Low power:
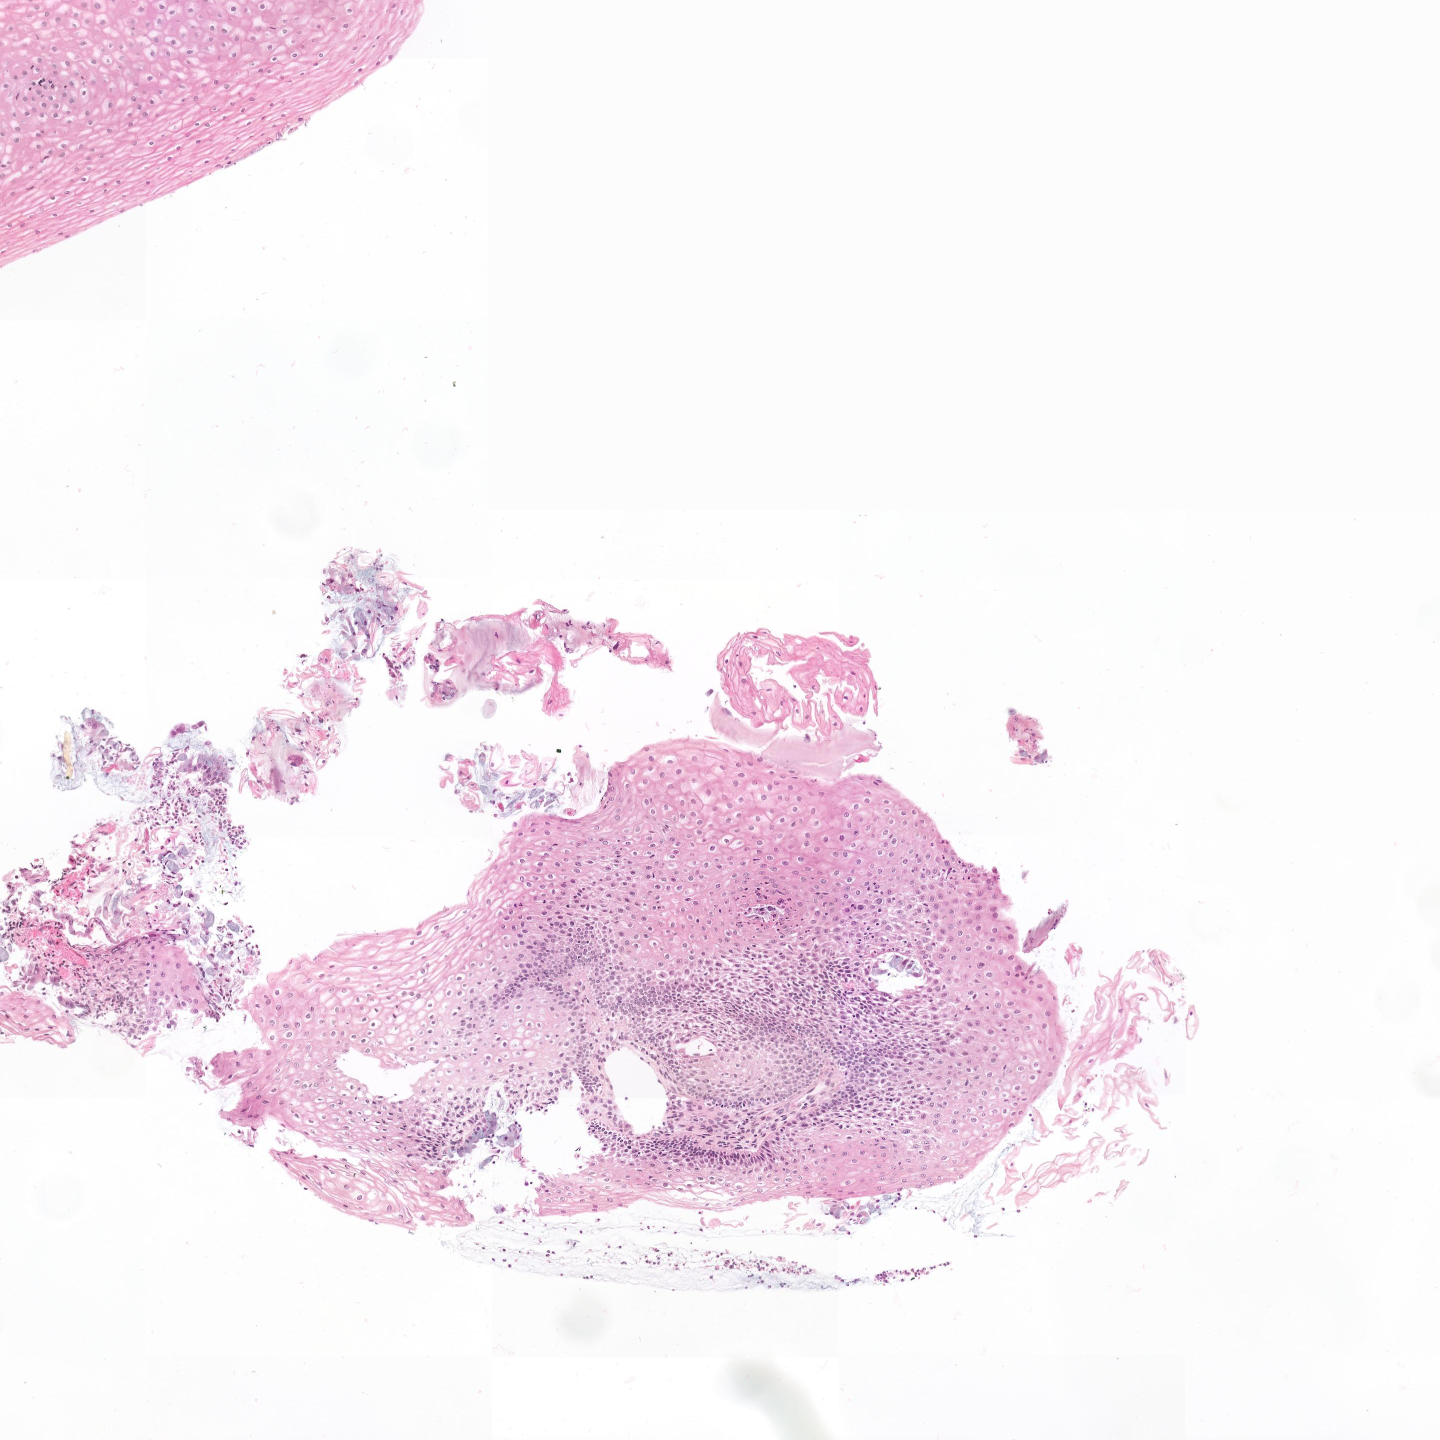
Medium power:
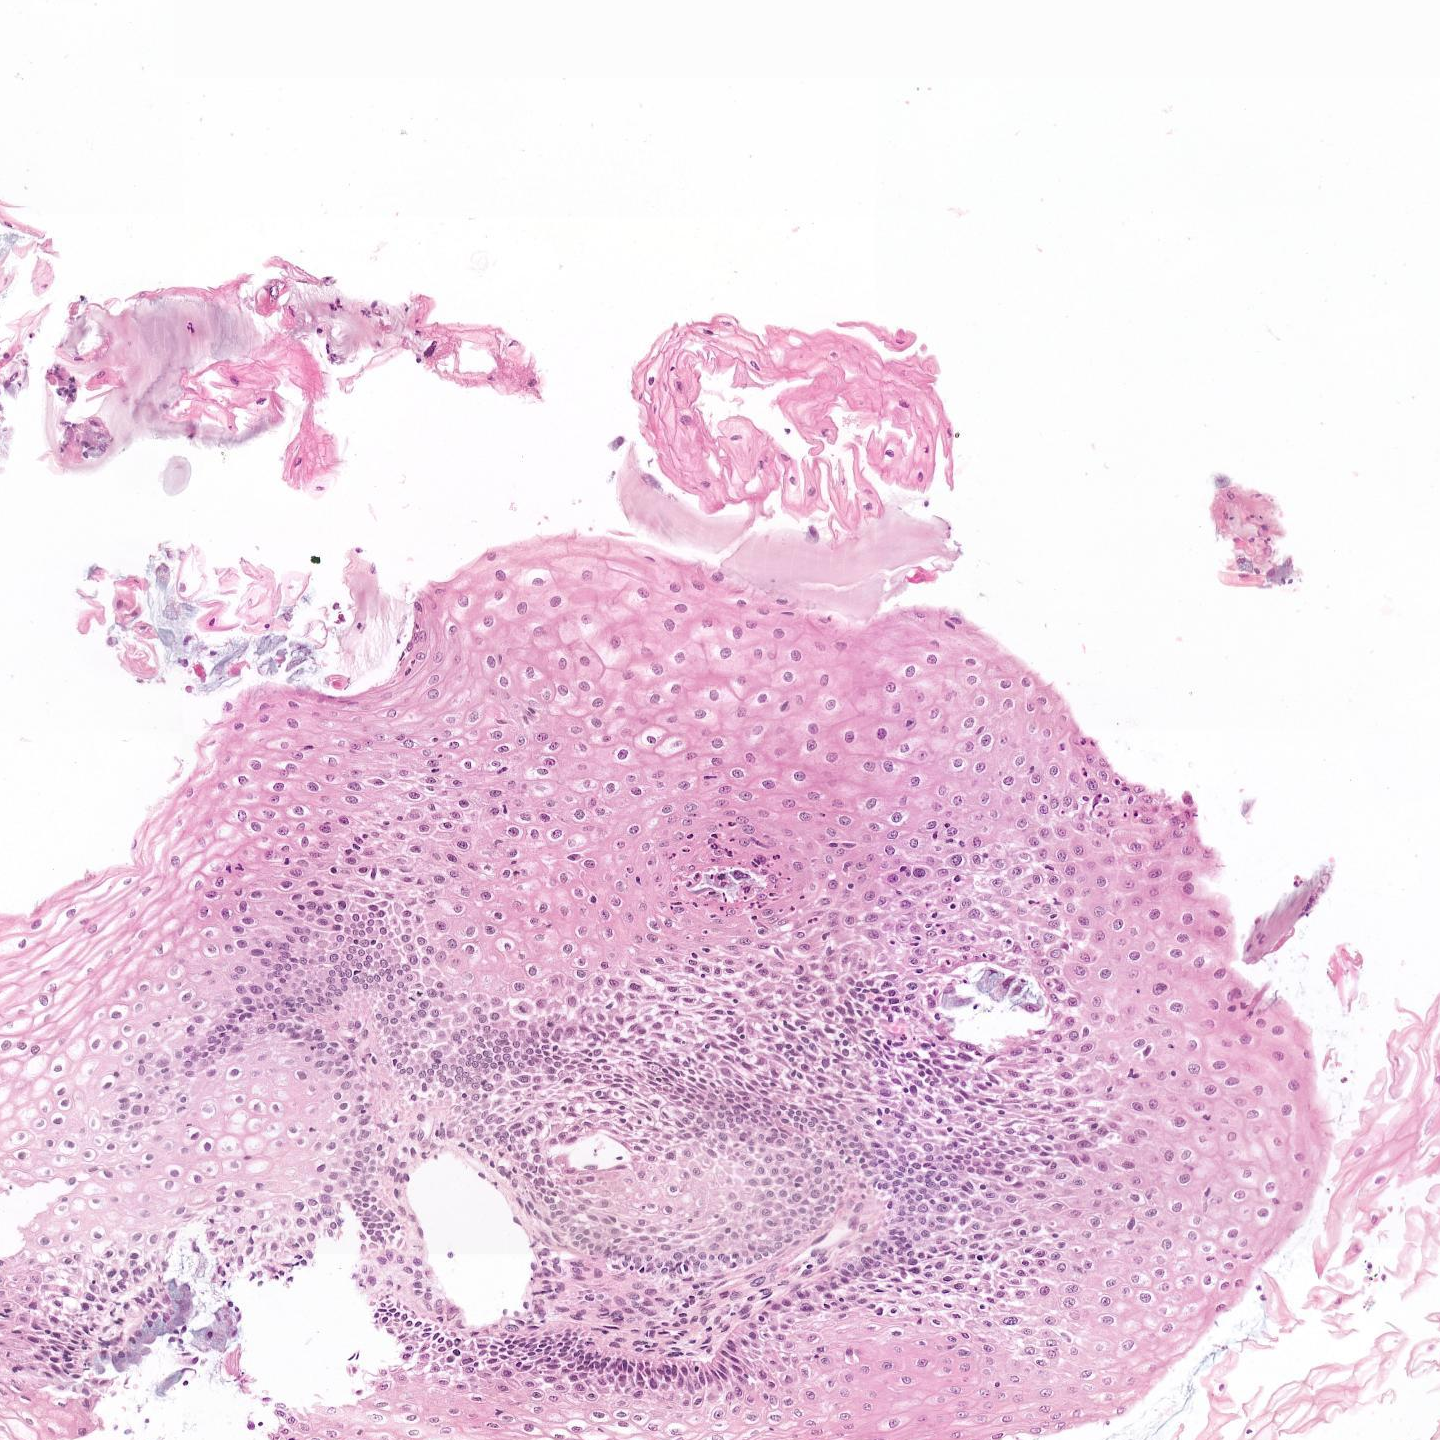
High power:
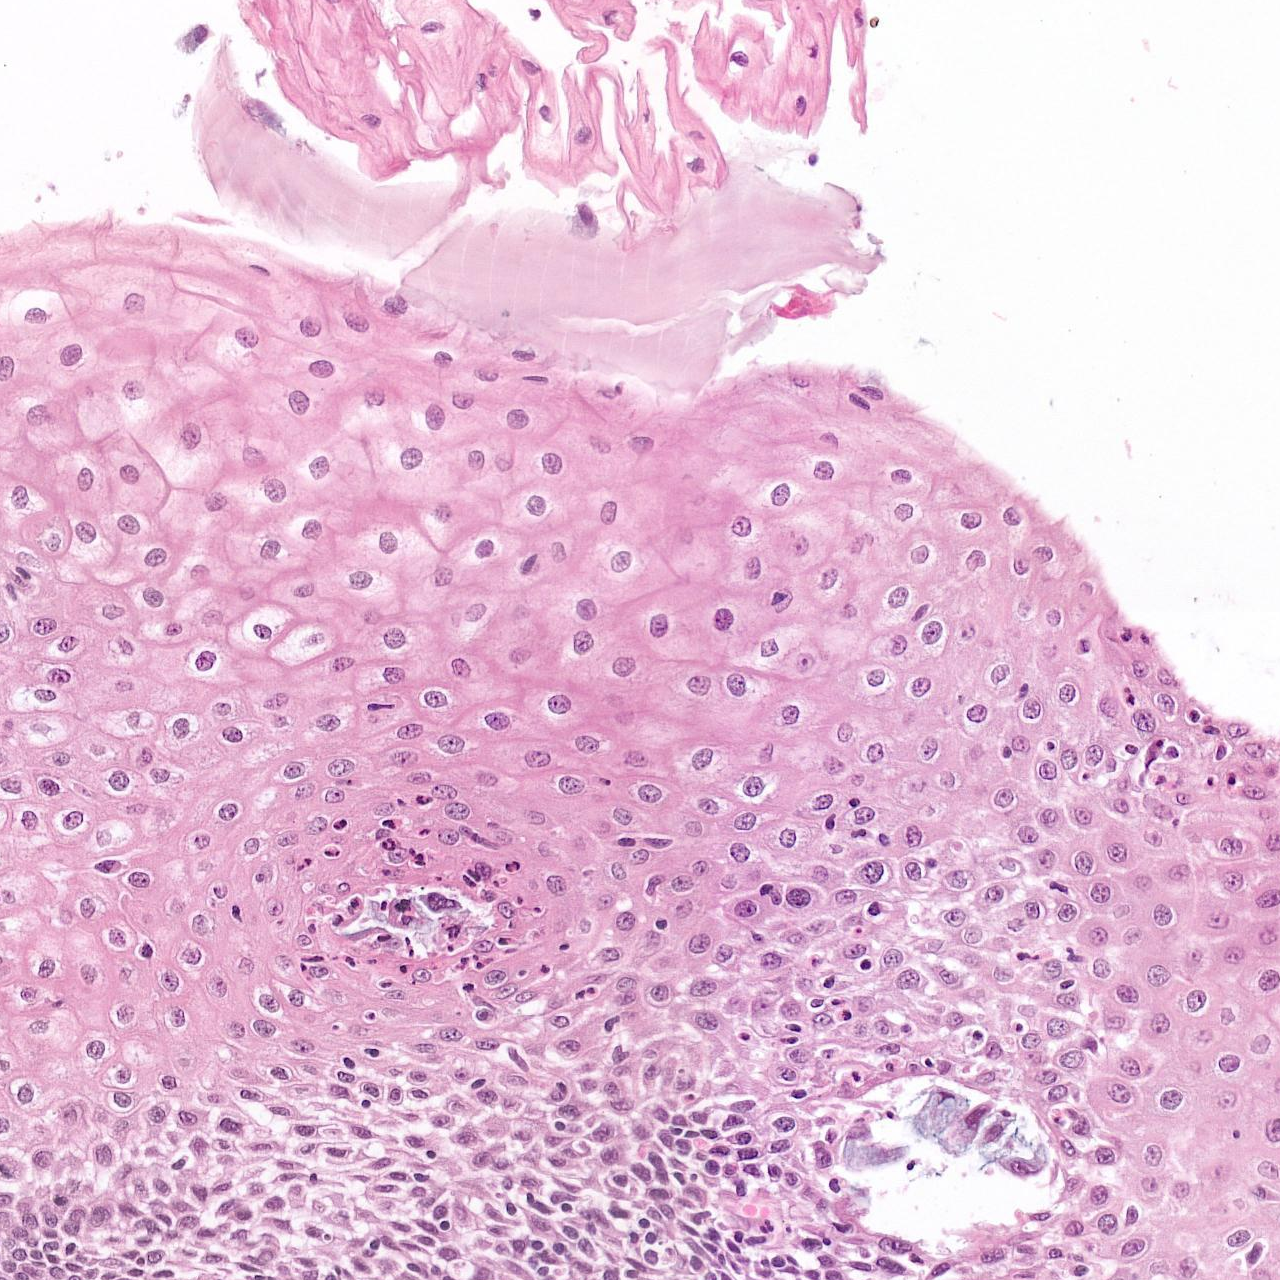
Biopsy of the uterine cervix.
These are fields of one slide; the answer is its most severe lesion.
Low-grade squamous intraepithelial lesion.